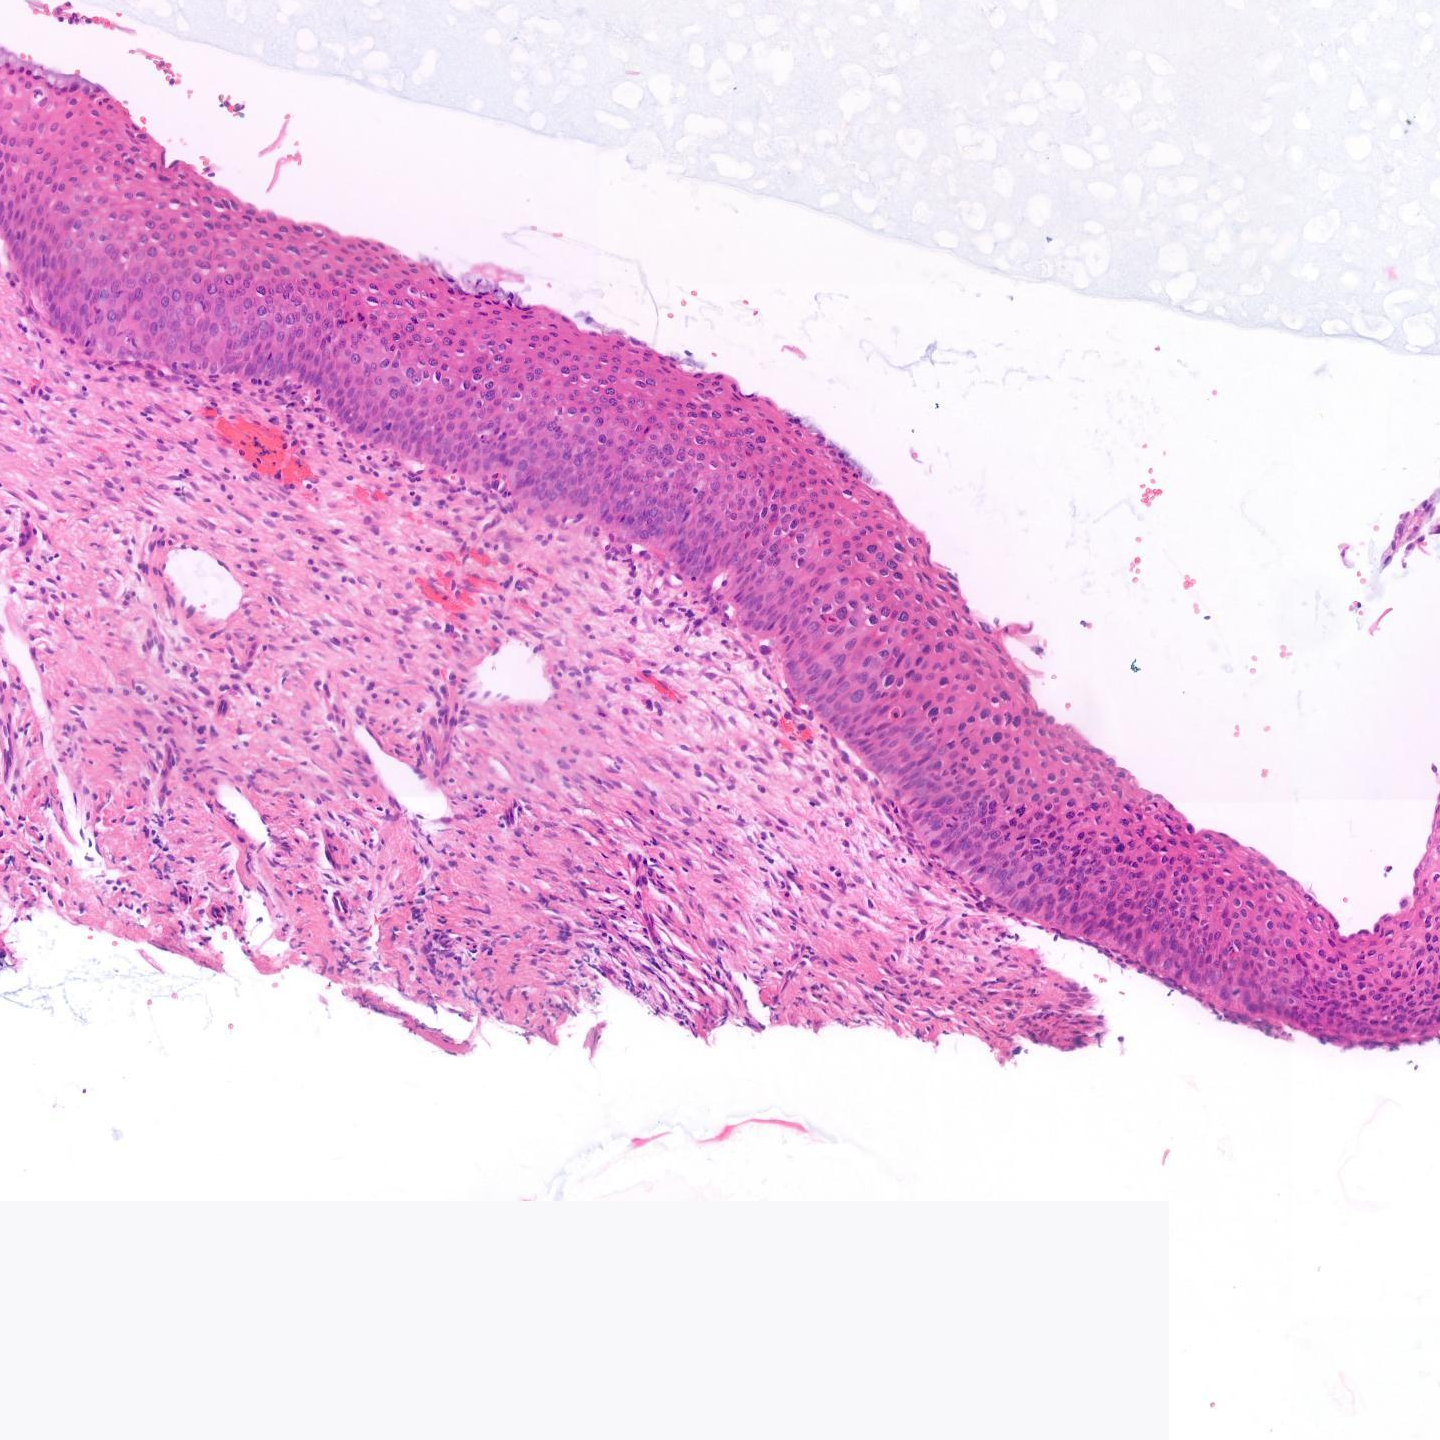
Cervical biopsy.
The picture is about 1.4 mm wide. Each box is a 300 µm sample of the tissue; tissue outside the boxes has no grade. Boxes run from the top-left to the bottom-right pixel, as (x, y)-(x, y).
High-grade squamous intraepithelial lesion: (86, 74)-(395, 384); (434, 238)-(743, 548); (882, 630)-(1191, 940)